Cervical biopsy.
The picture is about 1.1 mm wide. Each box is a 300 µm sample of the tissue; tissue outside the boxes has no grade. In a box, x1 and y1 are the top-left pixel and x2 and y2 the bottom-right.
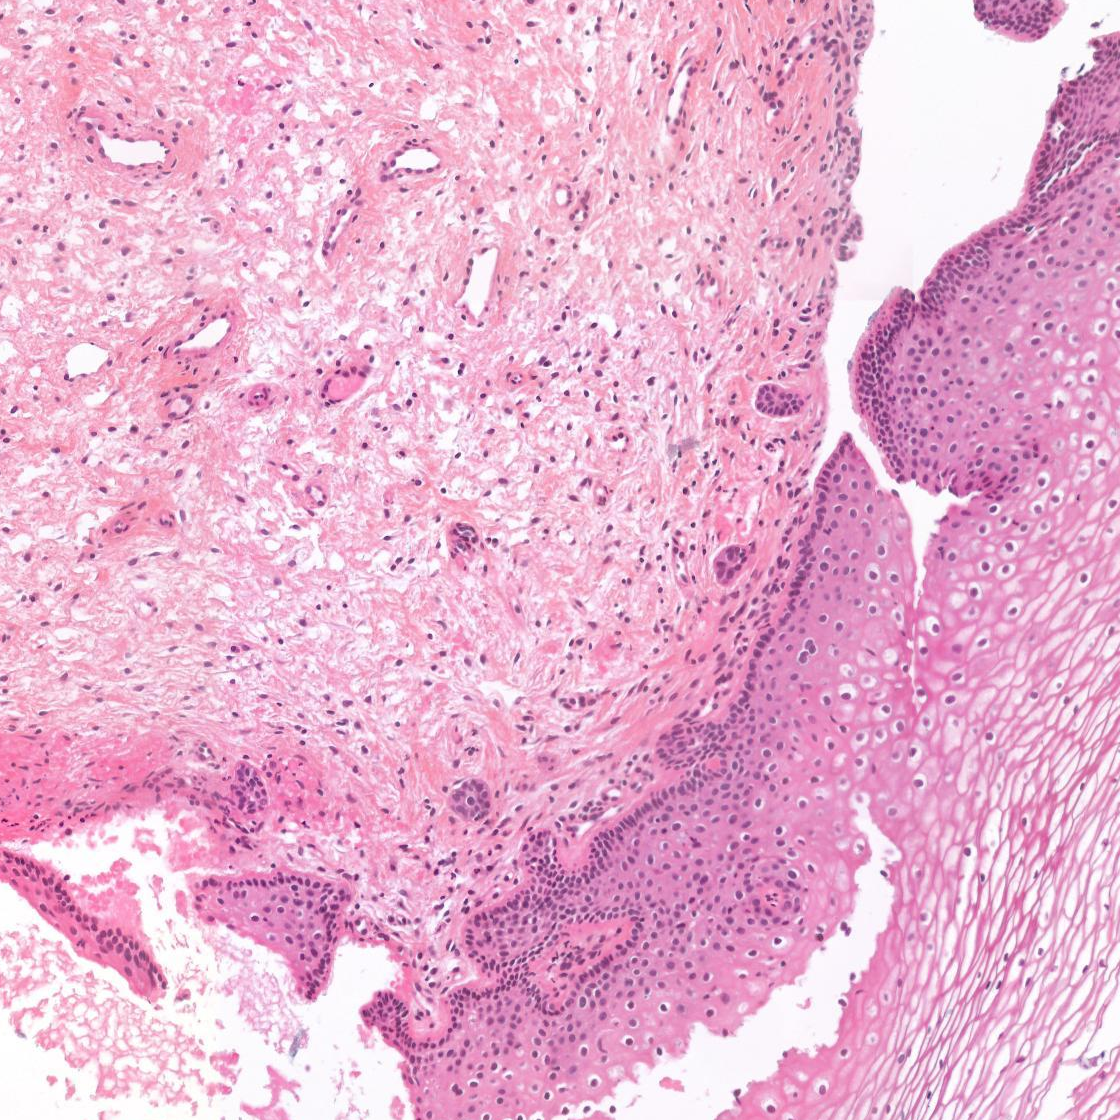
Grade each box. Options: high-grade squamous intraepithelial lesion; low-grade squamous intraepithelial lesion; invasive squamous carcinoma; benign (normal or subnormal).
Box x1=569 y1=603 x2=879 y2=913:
Benign (normal or subnormal).